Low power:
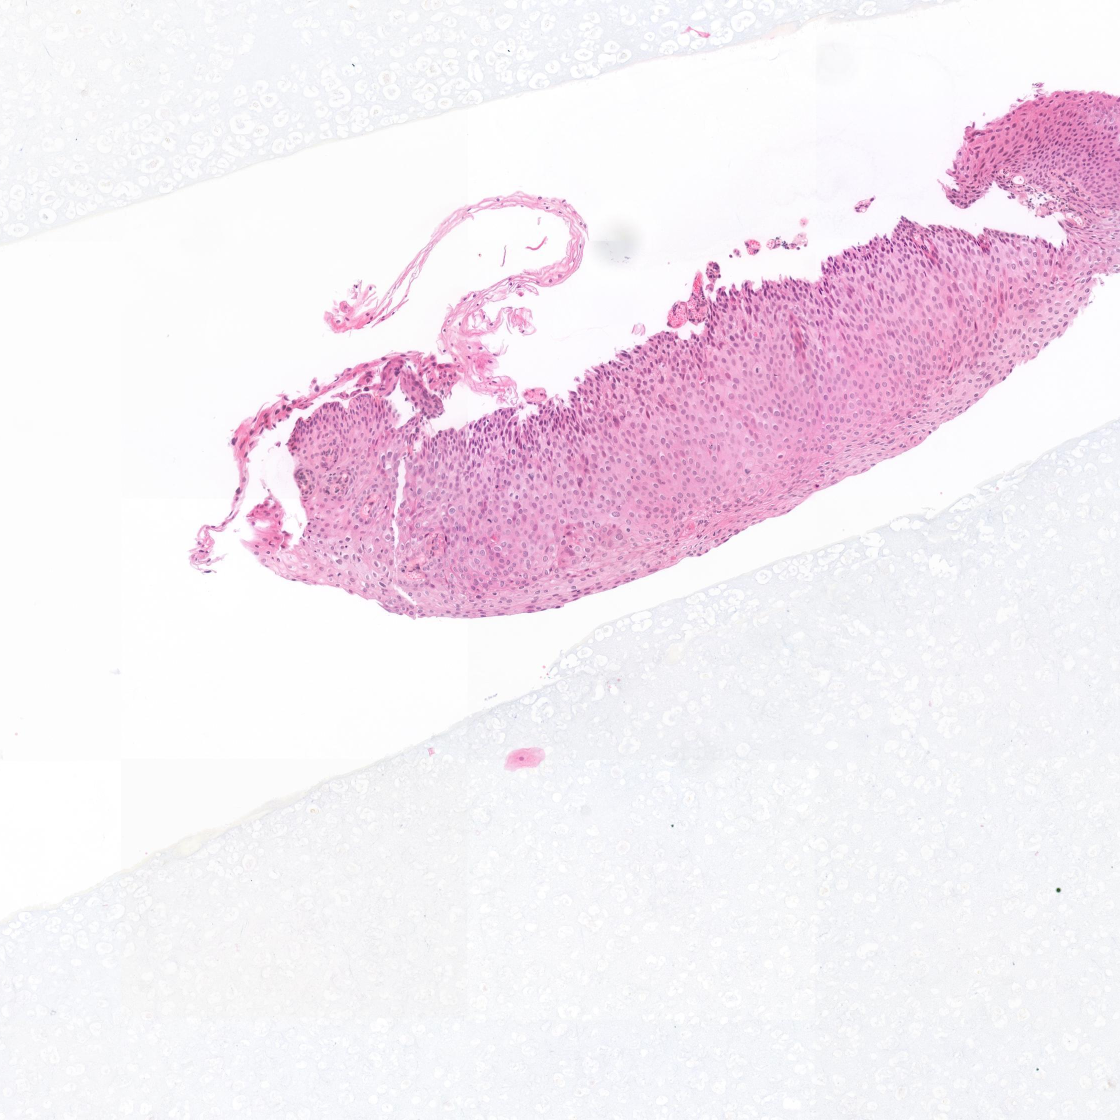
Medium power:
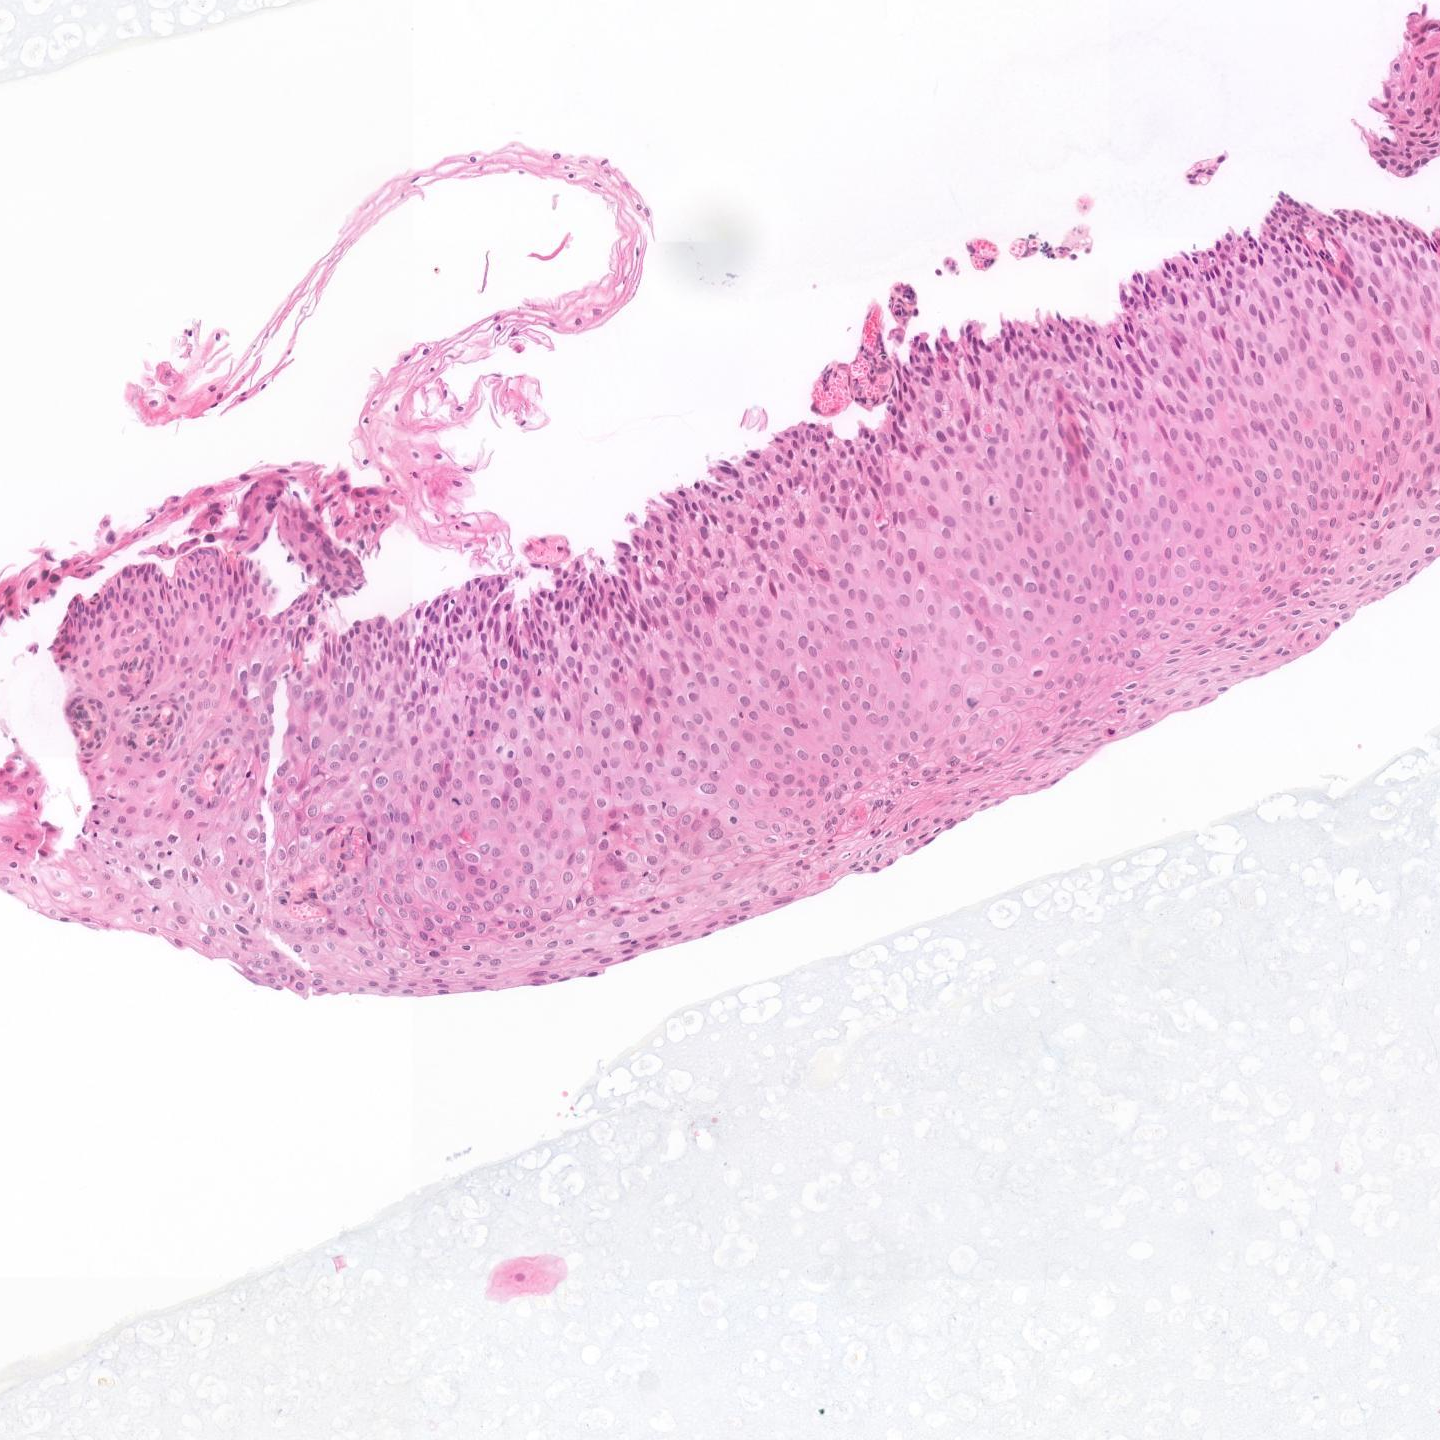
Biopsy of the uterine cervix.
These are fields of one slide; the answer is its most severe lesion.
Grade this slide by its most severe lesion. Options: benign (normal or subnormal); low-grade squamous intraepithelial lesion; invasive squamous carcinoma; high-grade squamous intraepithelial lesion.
High-grade squamous intraepithelial lesion.